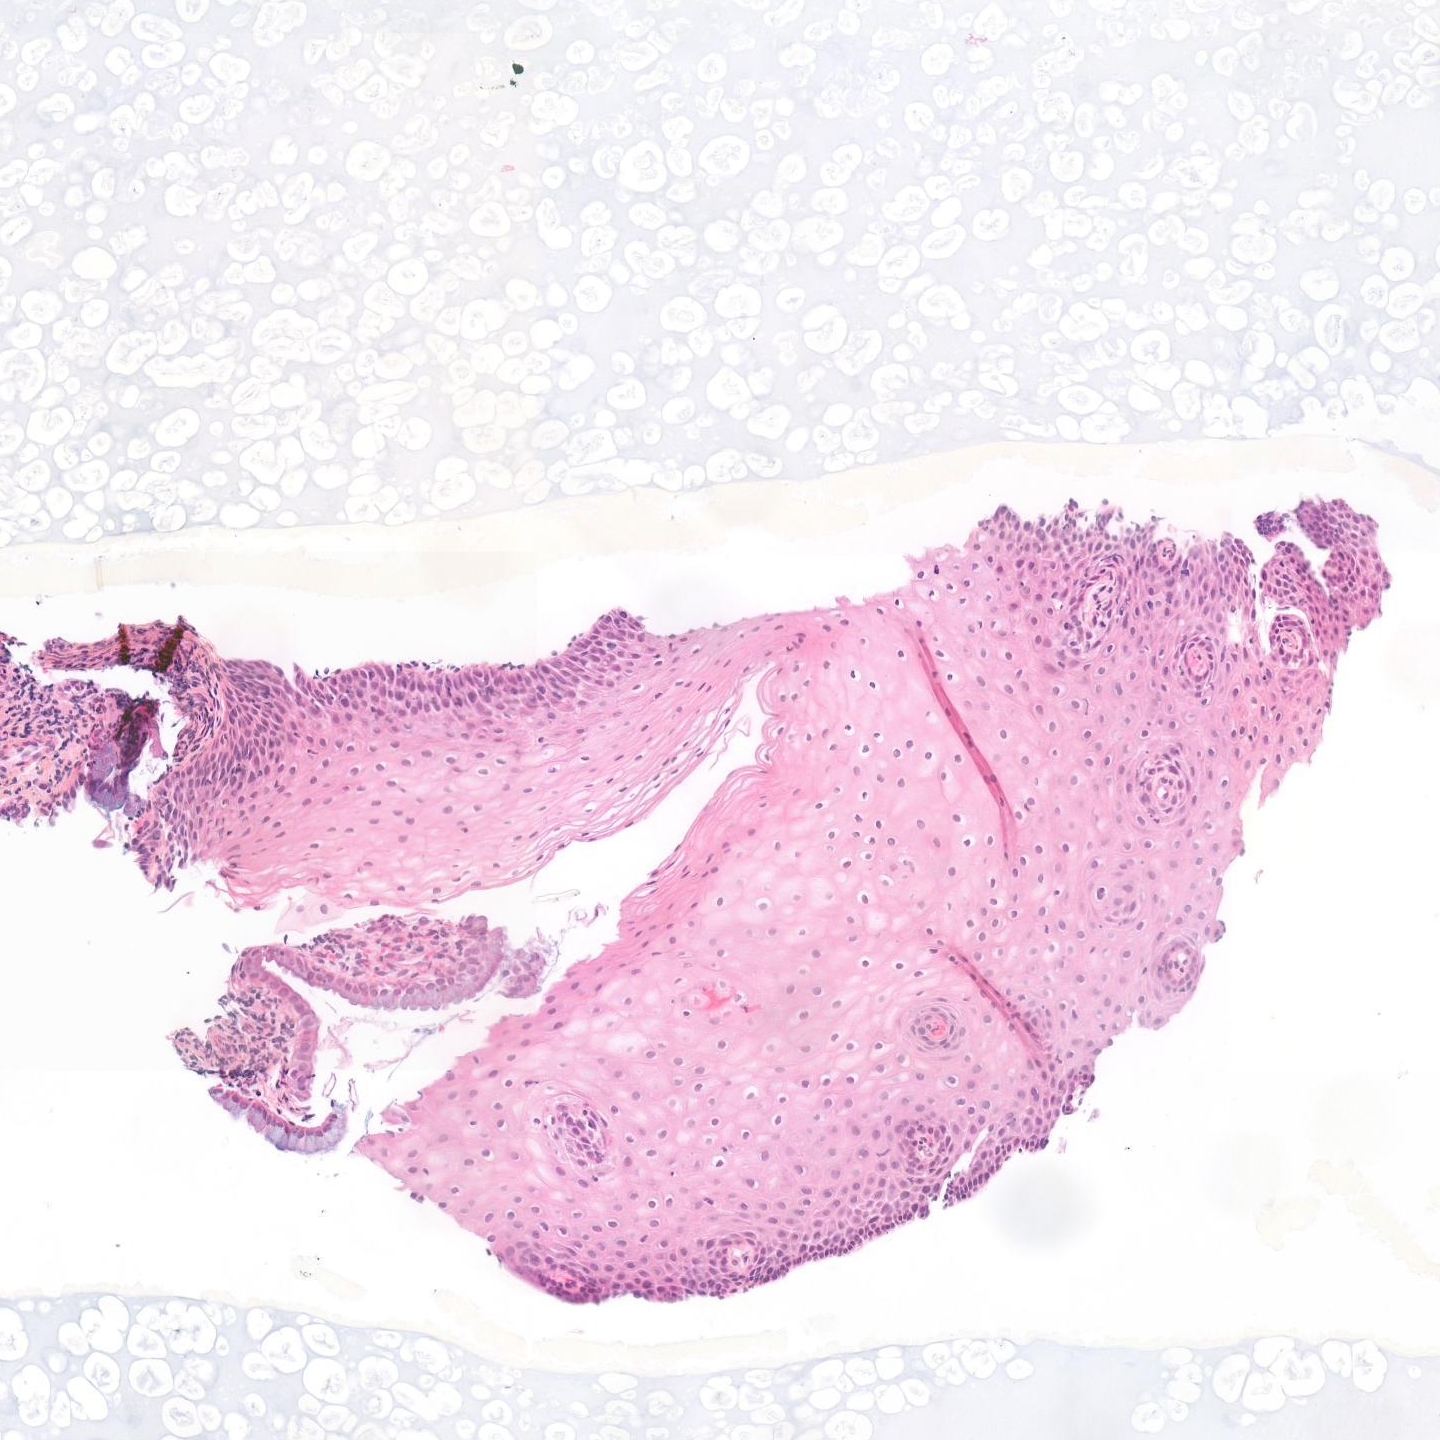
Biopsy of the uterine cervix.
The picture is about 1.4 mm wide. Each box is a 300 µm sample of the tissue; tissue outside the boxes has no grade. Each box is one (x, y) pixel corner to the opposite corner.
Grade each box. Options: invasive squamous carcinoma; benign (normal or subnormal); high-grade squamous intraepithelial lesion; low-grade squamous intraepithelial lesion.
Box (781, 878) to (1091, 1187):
Benign (normal or subnormal).
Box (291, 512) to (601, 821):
Benign (normal or subnormal).